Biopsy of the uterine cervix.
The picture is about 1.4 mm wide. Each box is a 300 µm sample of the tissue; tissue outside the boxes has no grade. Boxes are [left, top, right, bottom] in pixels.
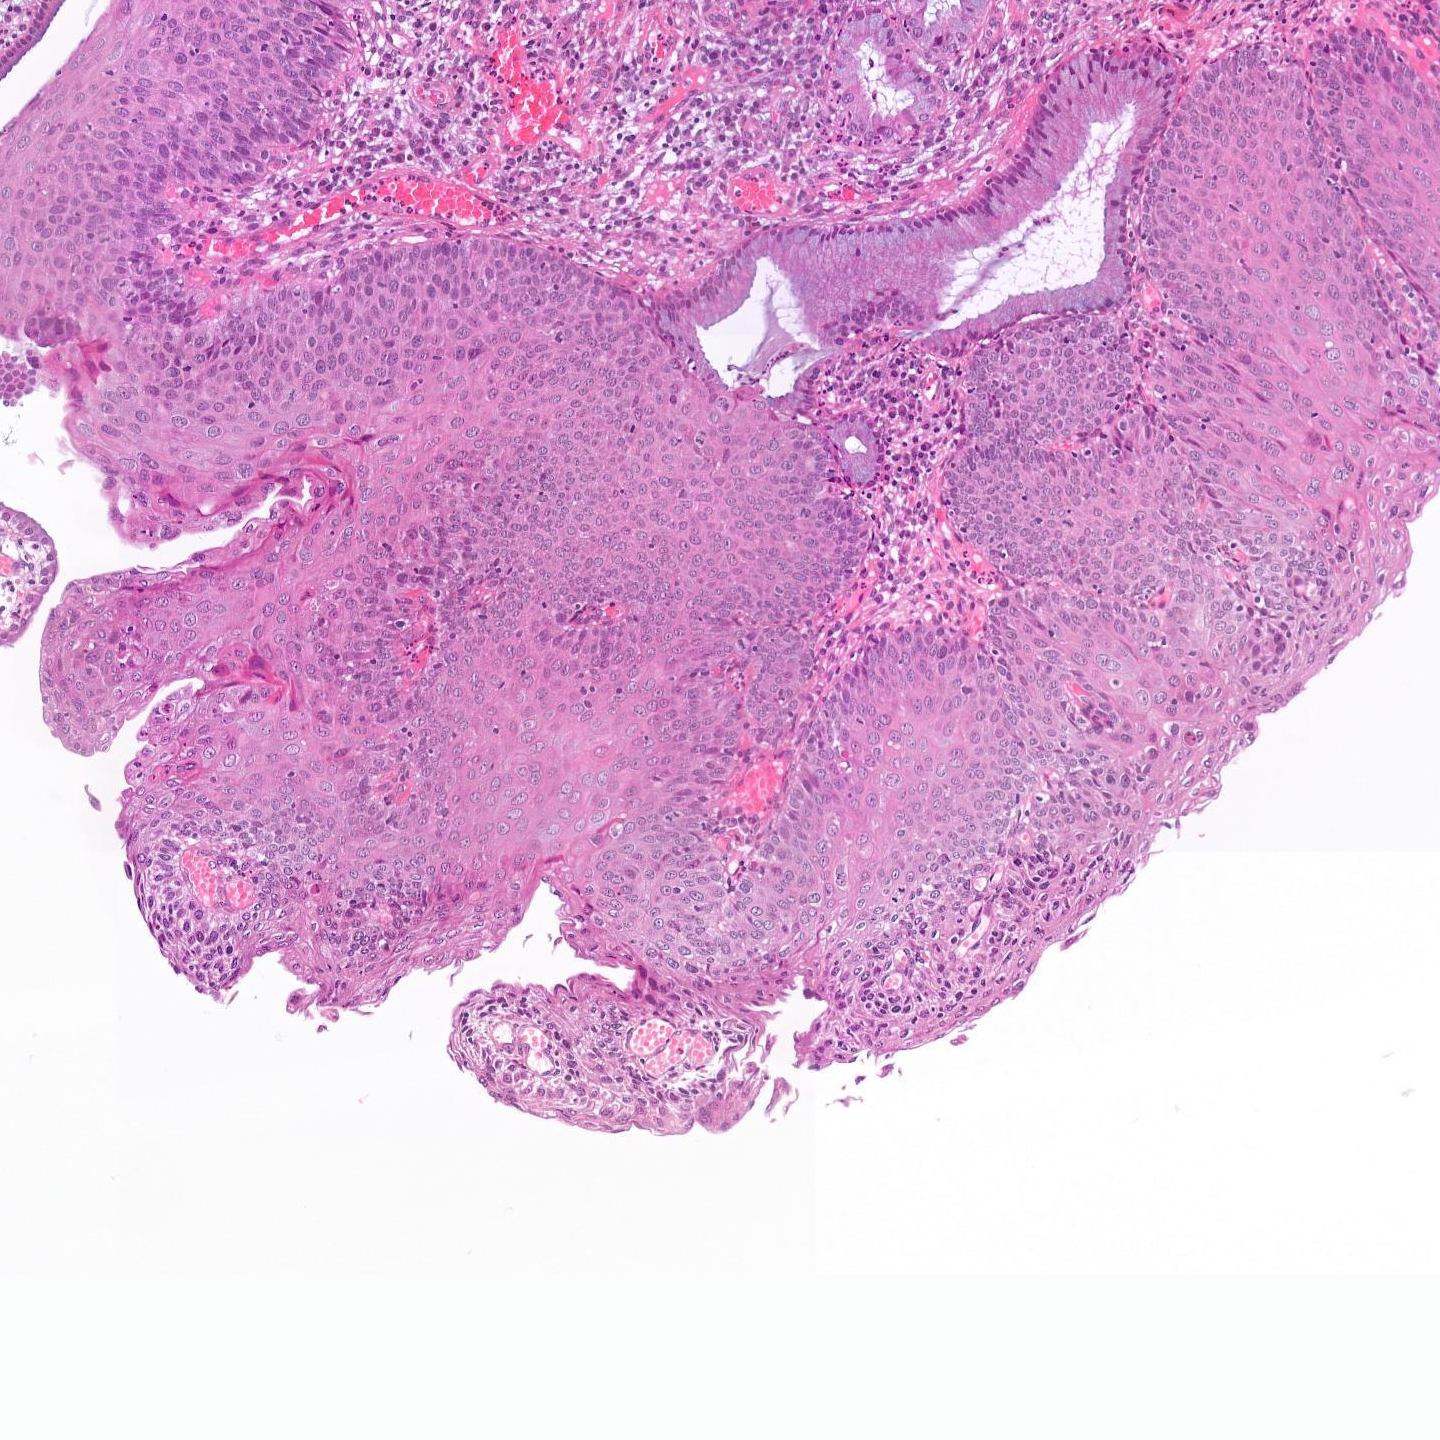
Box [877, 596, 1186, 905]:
HSIL (high-grade squamous intraepithelial lesion).